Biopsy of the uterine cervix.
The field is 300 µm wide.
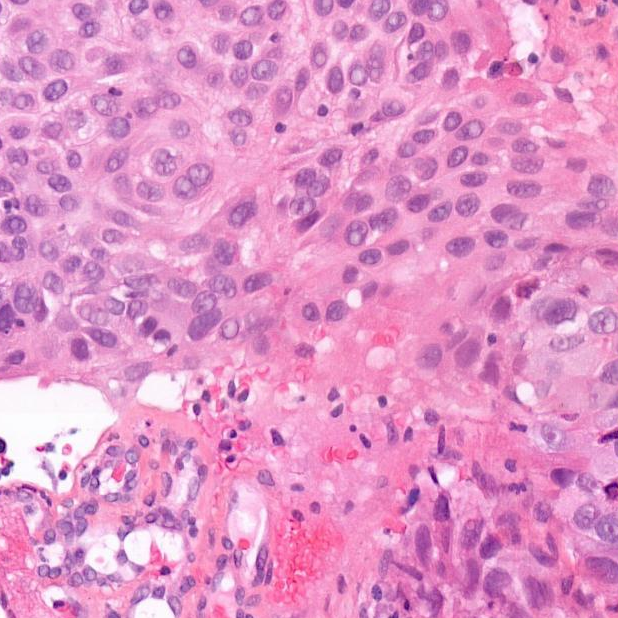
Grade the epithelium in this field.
Invasive squamous carcinoma.